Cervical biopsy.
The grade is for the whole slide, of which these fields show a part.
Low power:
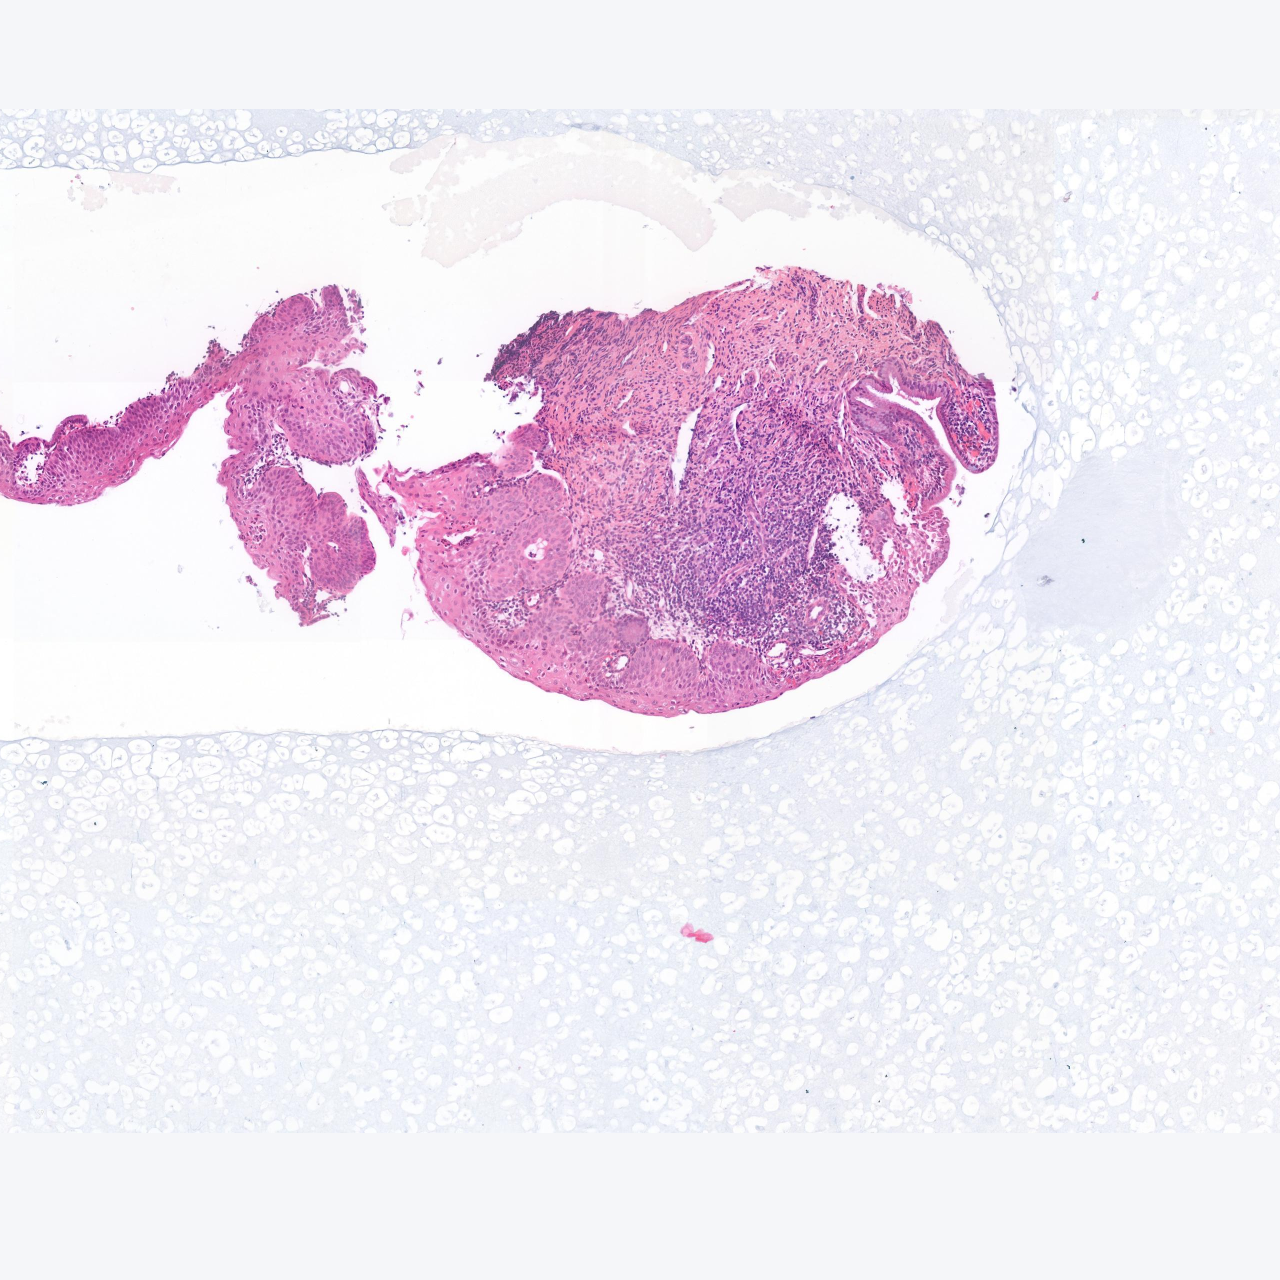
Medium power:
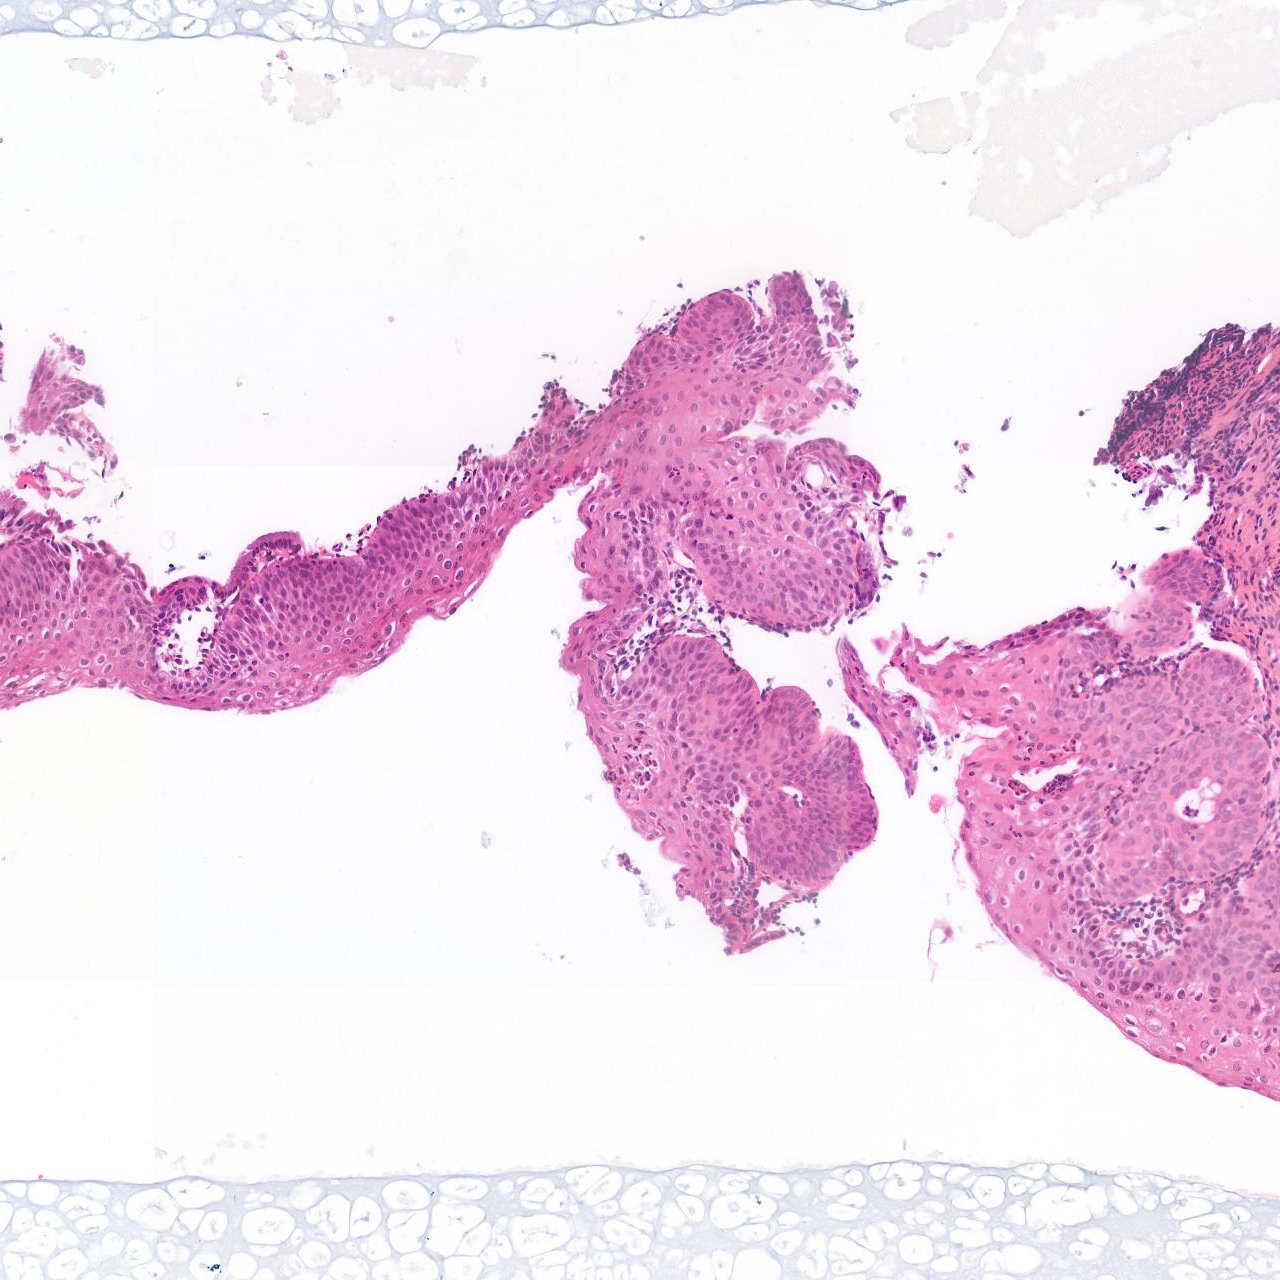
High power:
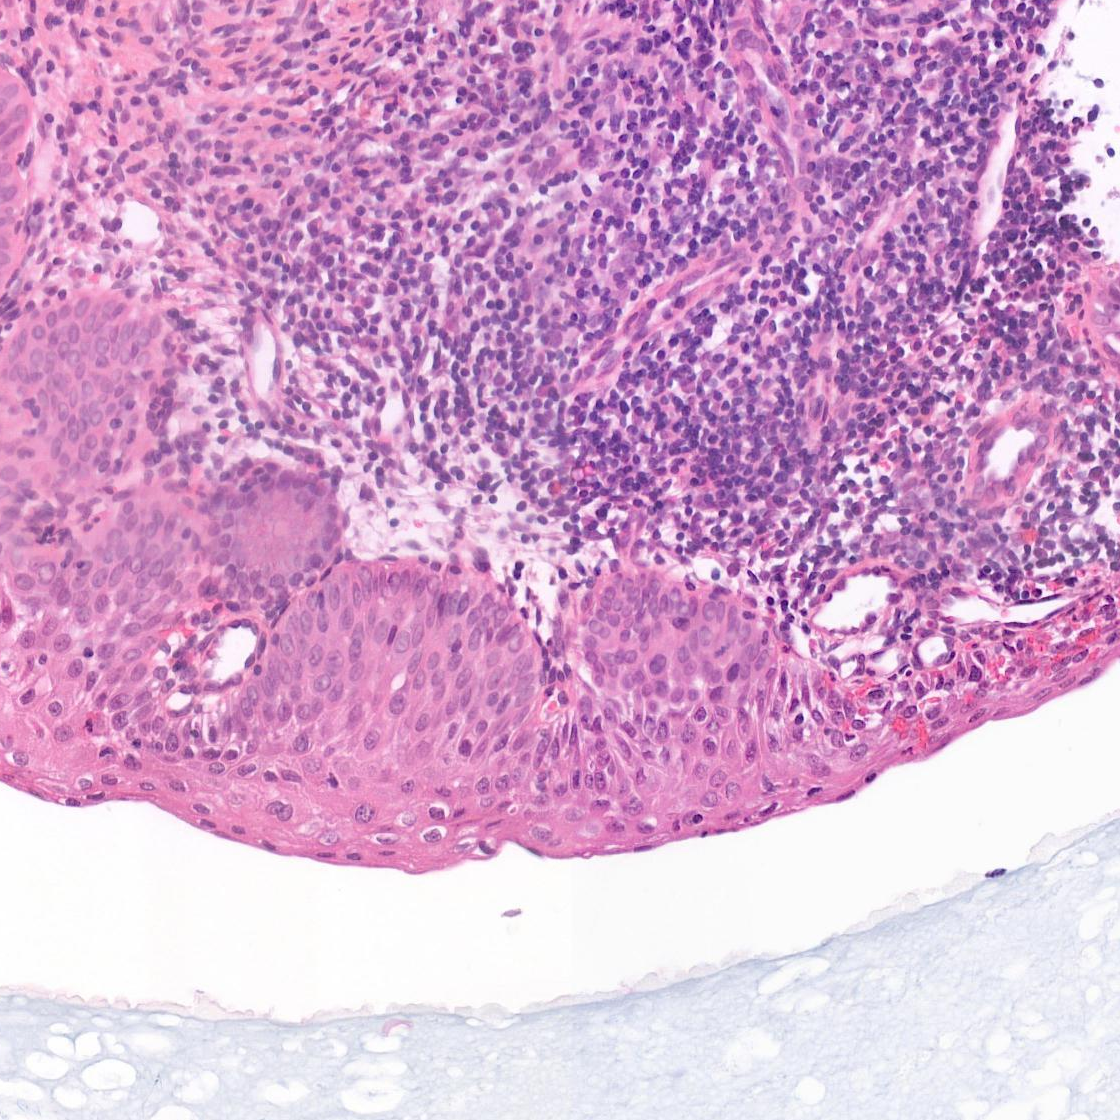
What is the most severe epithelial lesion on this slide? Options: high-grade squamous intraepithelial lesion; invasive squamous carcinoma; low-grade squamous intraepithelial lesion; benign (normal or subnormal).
Low-grade squamous intraepithelial lesion.